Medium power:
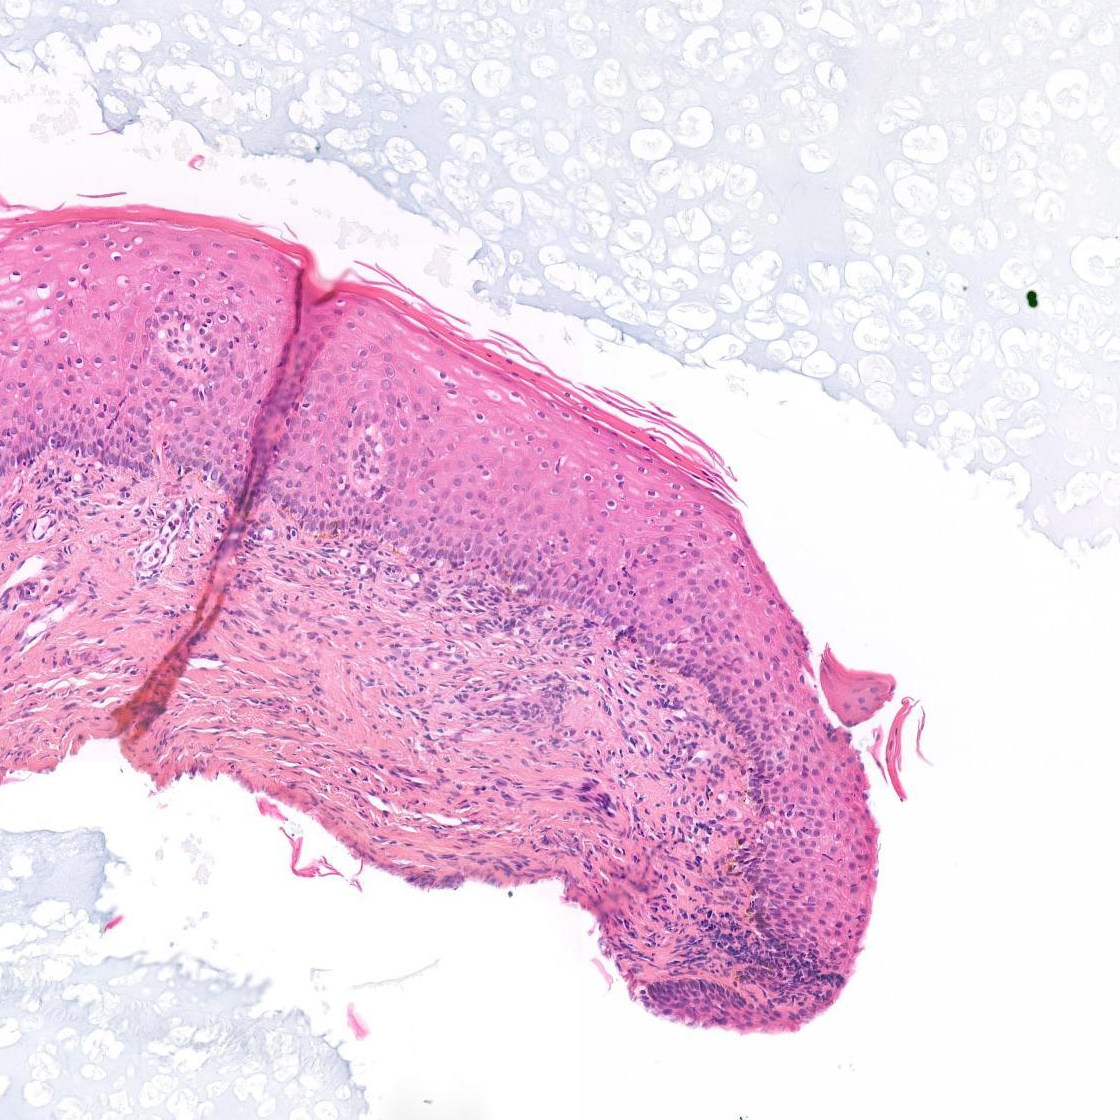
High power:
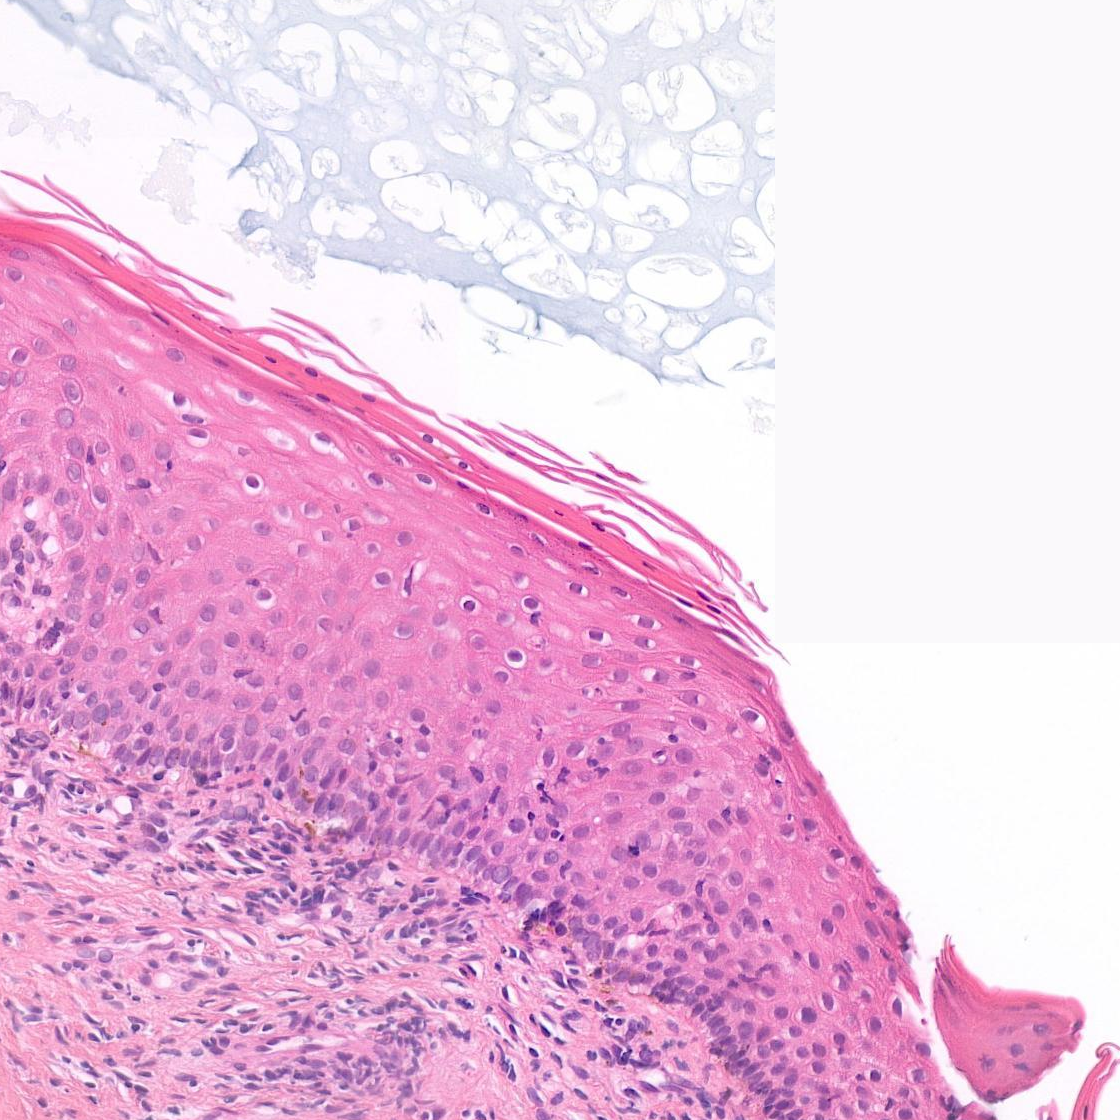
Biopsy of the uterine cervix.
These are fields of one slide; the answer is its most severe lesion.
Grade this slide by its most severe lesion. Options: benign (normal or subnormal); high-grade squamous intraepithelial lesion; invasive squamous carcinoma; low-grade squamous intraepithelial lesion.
Benign (normal or subnormal).